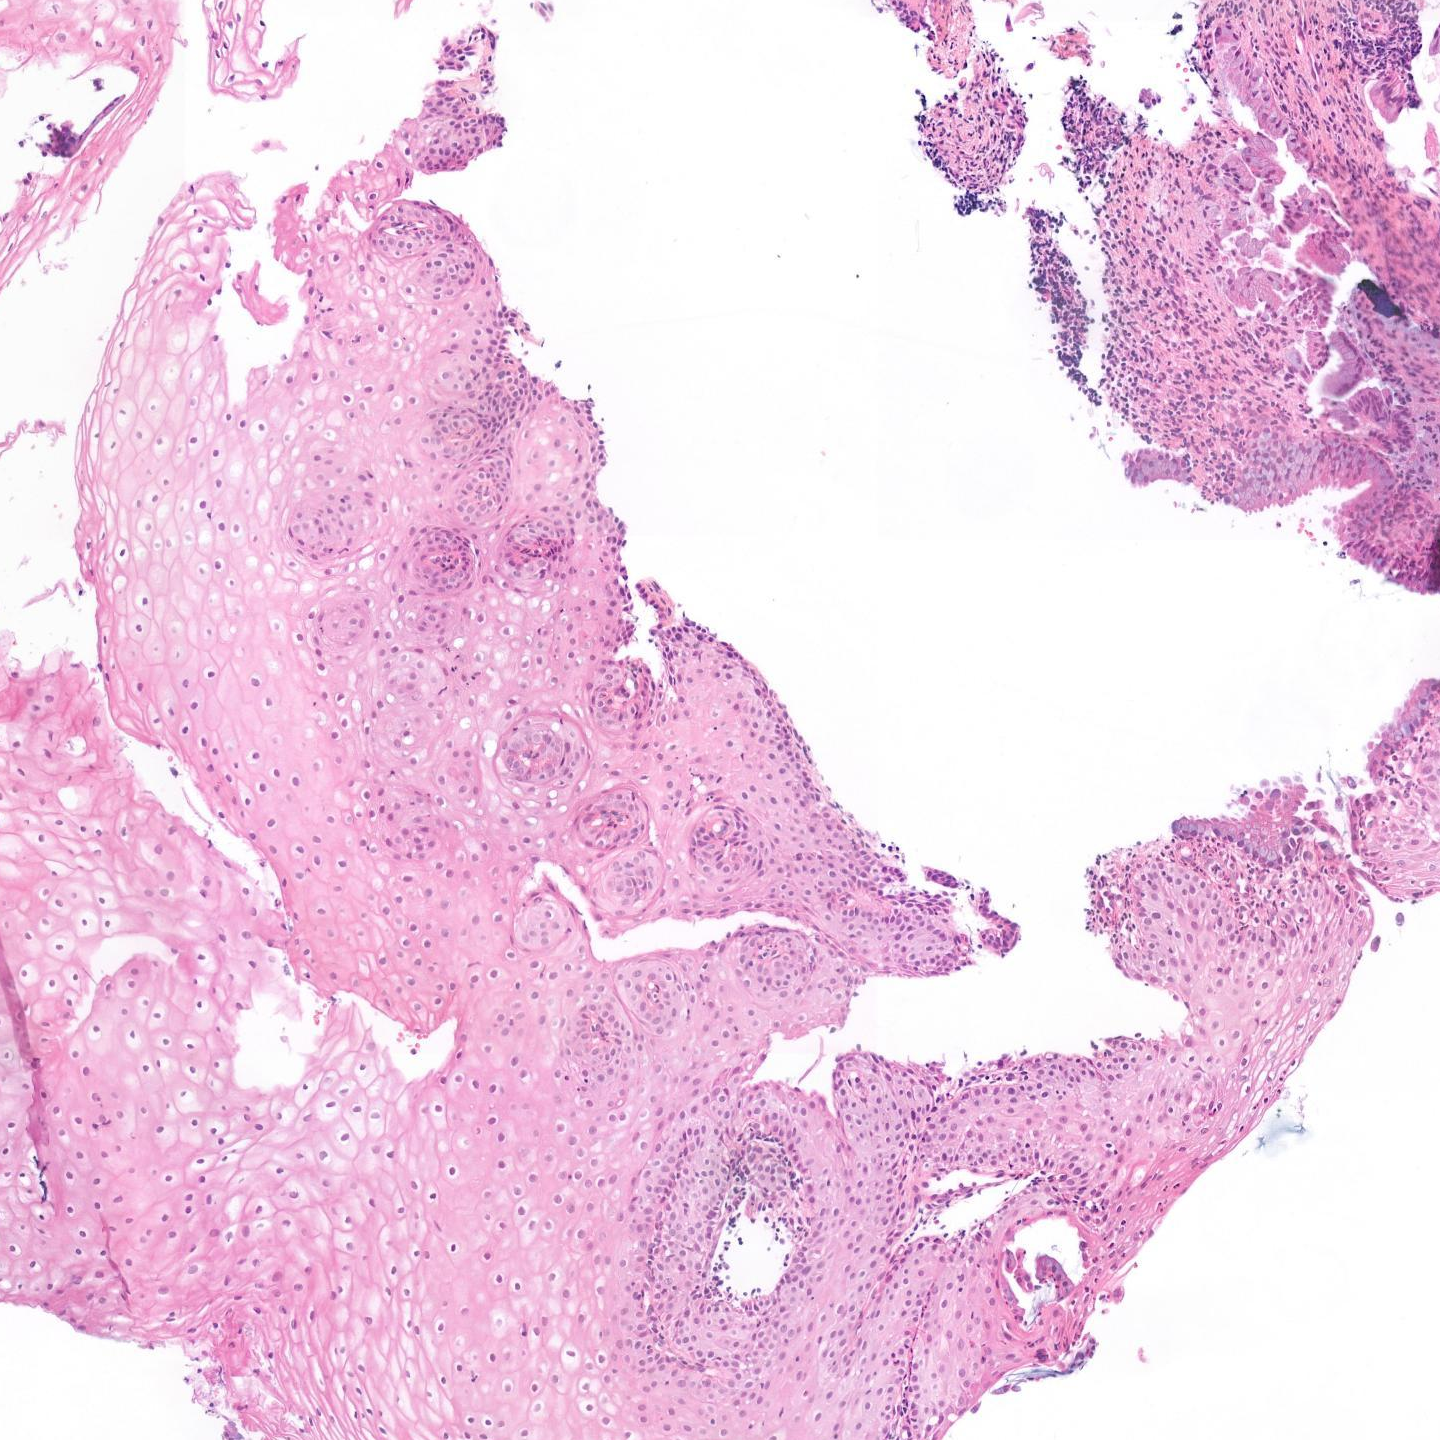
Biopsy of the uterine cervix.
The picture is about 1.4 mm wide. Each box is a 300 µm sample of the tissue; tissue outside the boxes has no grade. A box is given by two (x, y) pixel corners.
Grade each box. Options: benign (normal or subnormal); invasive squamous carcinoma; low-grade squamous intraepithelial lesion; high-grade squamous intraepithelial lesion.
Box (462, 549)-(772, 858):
Benign (normal or subnormal).
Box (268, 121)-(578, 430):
Benign (normal or subnormal).
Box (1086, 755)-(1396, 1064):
Benign (normal or subnormal).